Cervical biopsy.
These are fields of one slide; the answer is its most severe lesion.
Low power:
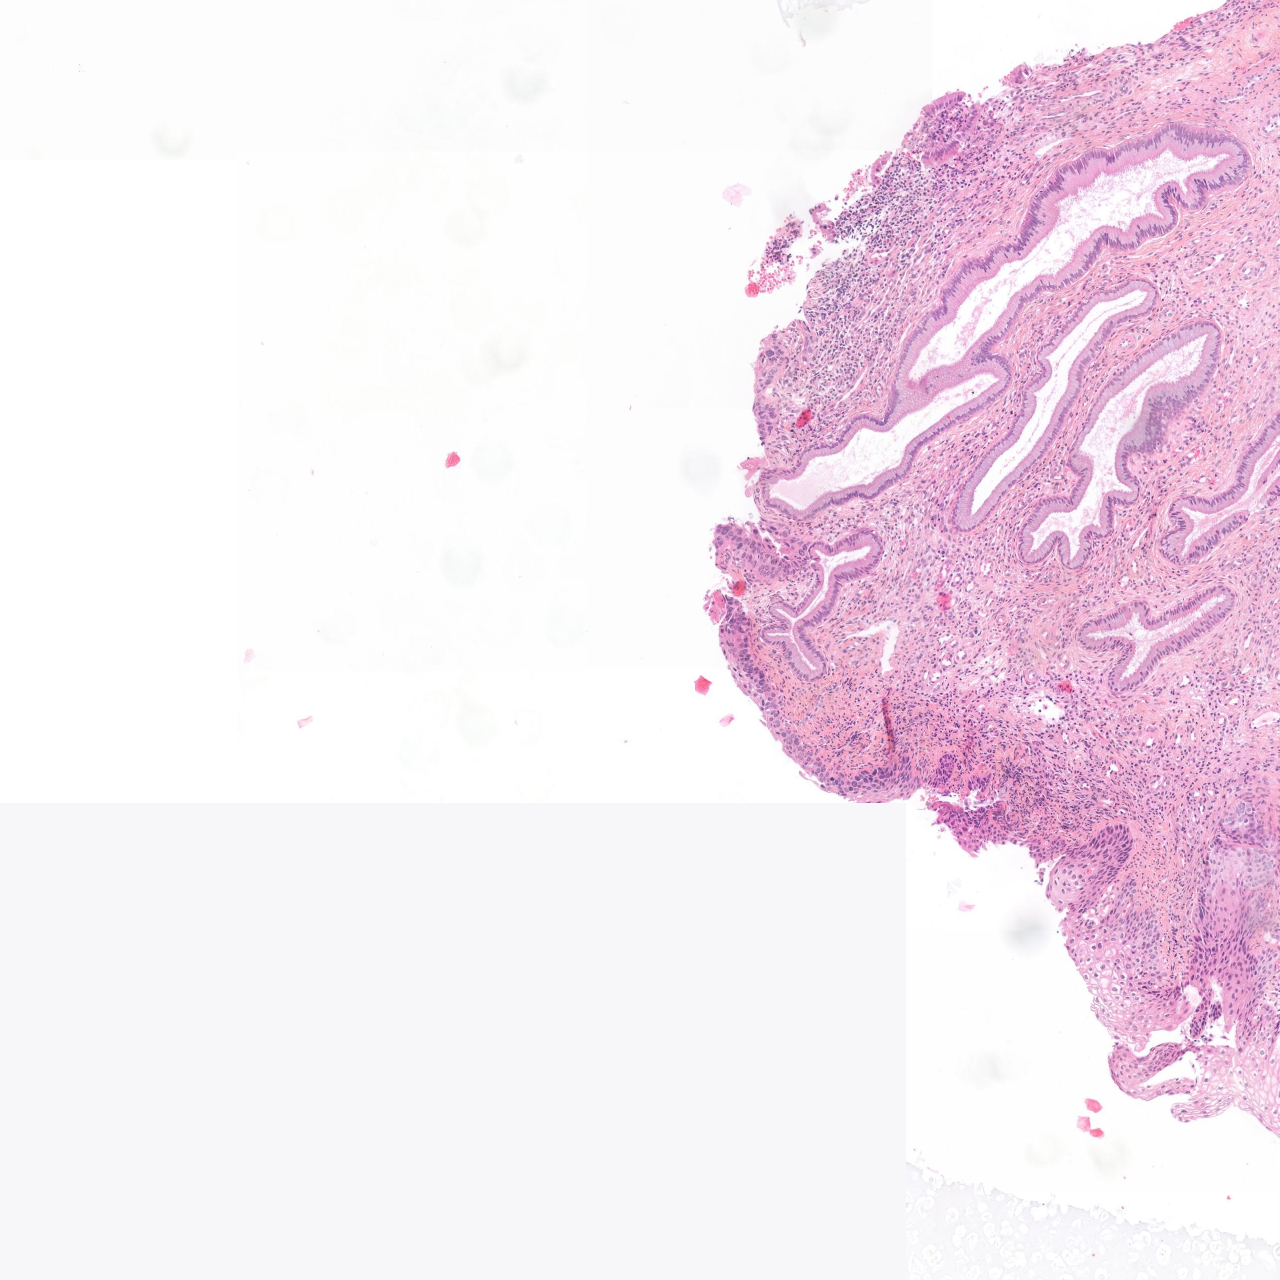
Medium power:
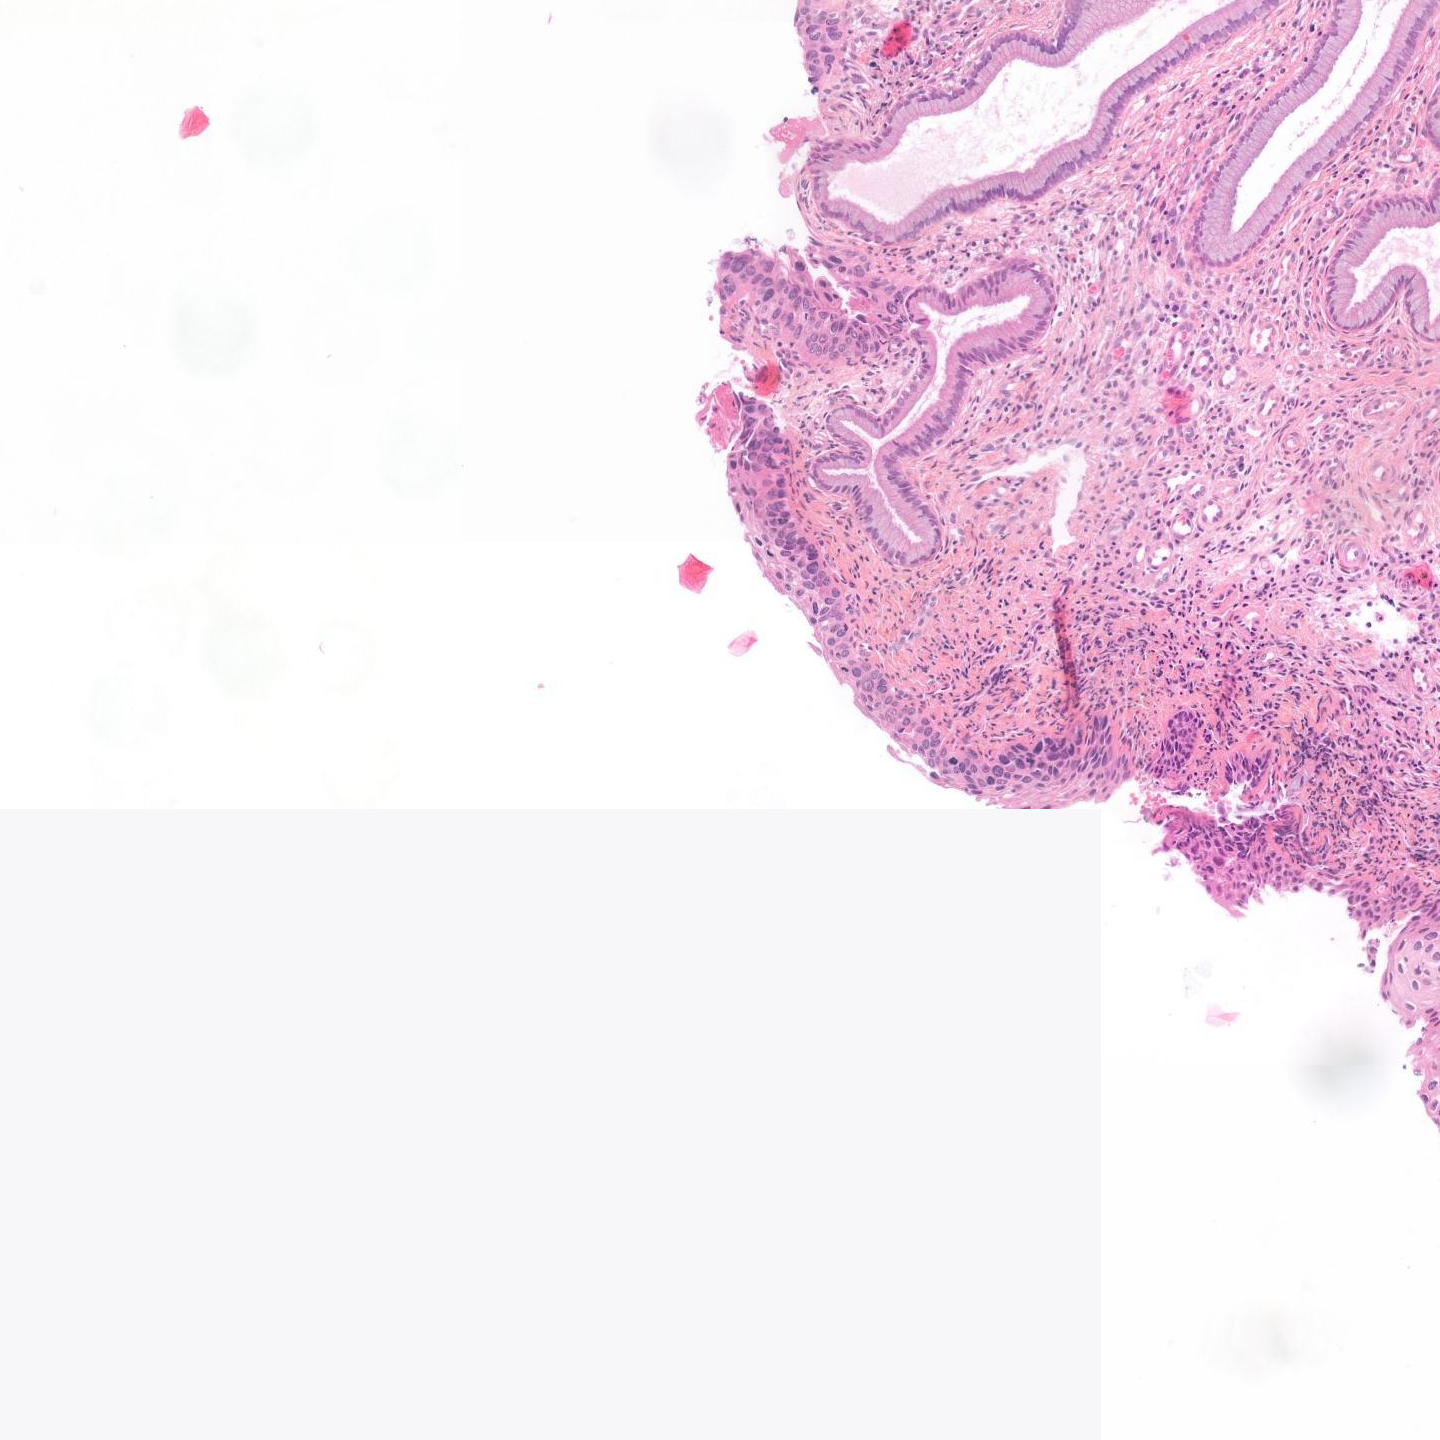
Slide grade: high-grade squamous intraepithelial lesion.